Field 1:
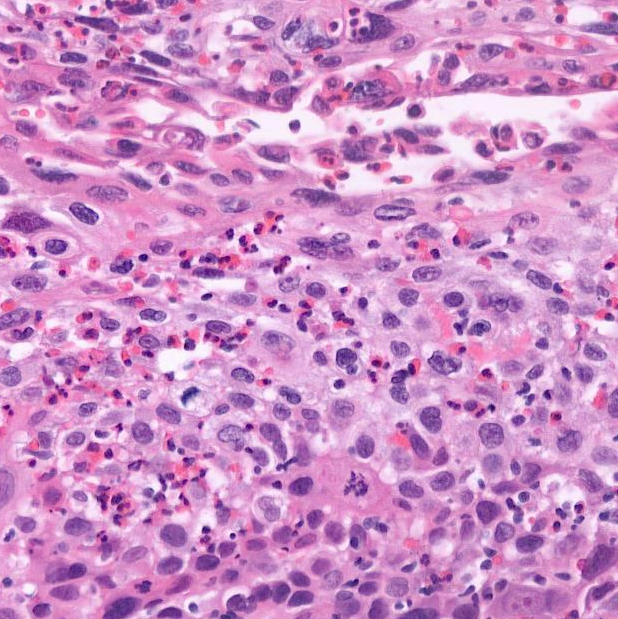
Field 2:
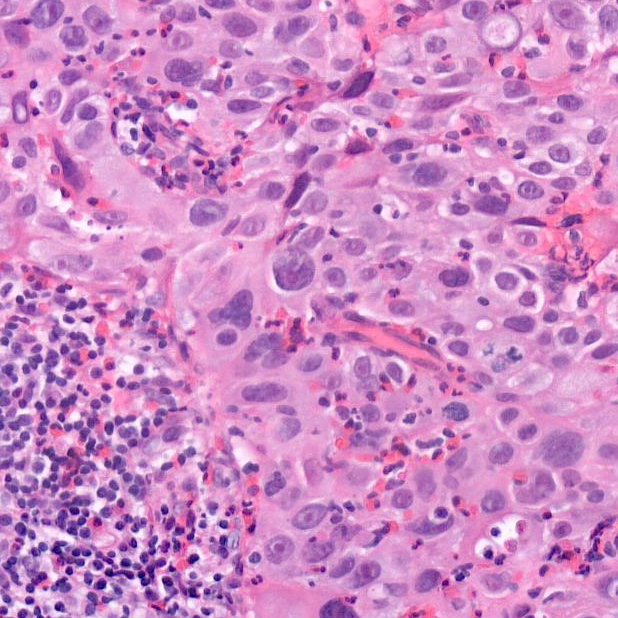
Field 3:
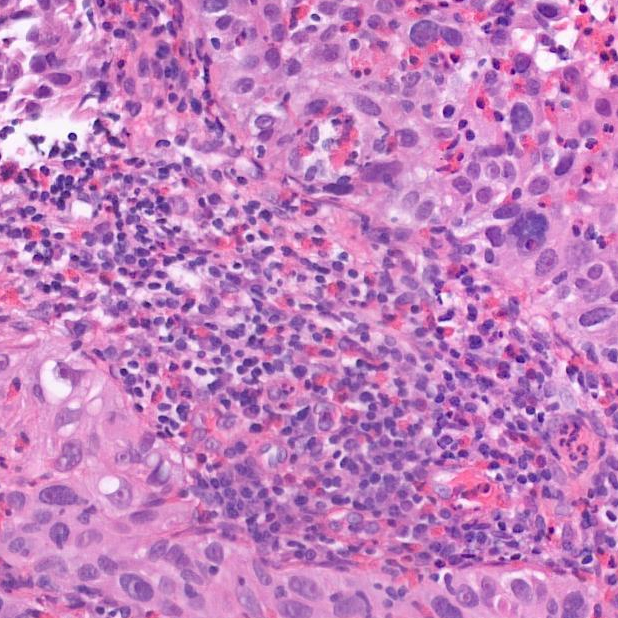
Cervical biopsy.
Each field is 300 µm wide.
Field 1: invasive cancer (squamous carcinoma).
Field 2: invasive cancer (squamous carcinoma).
Field 3: invasive cancer (squamous carcinoma).